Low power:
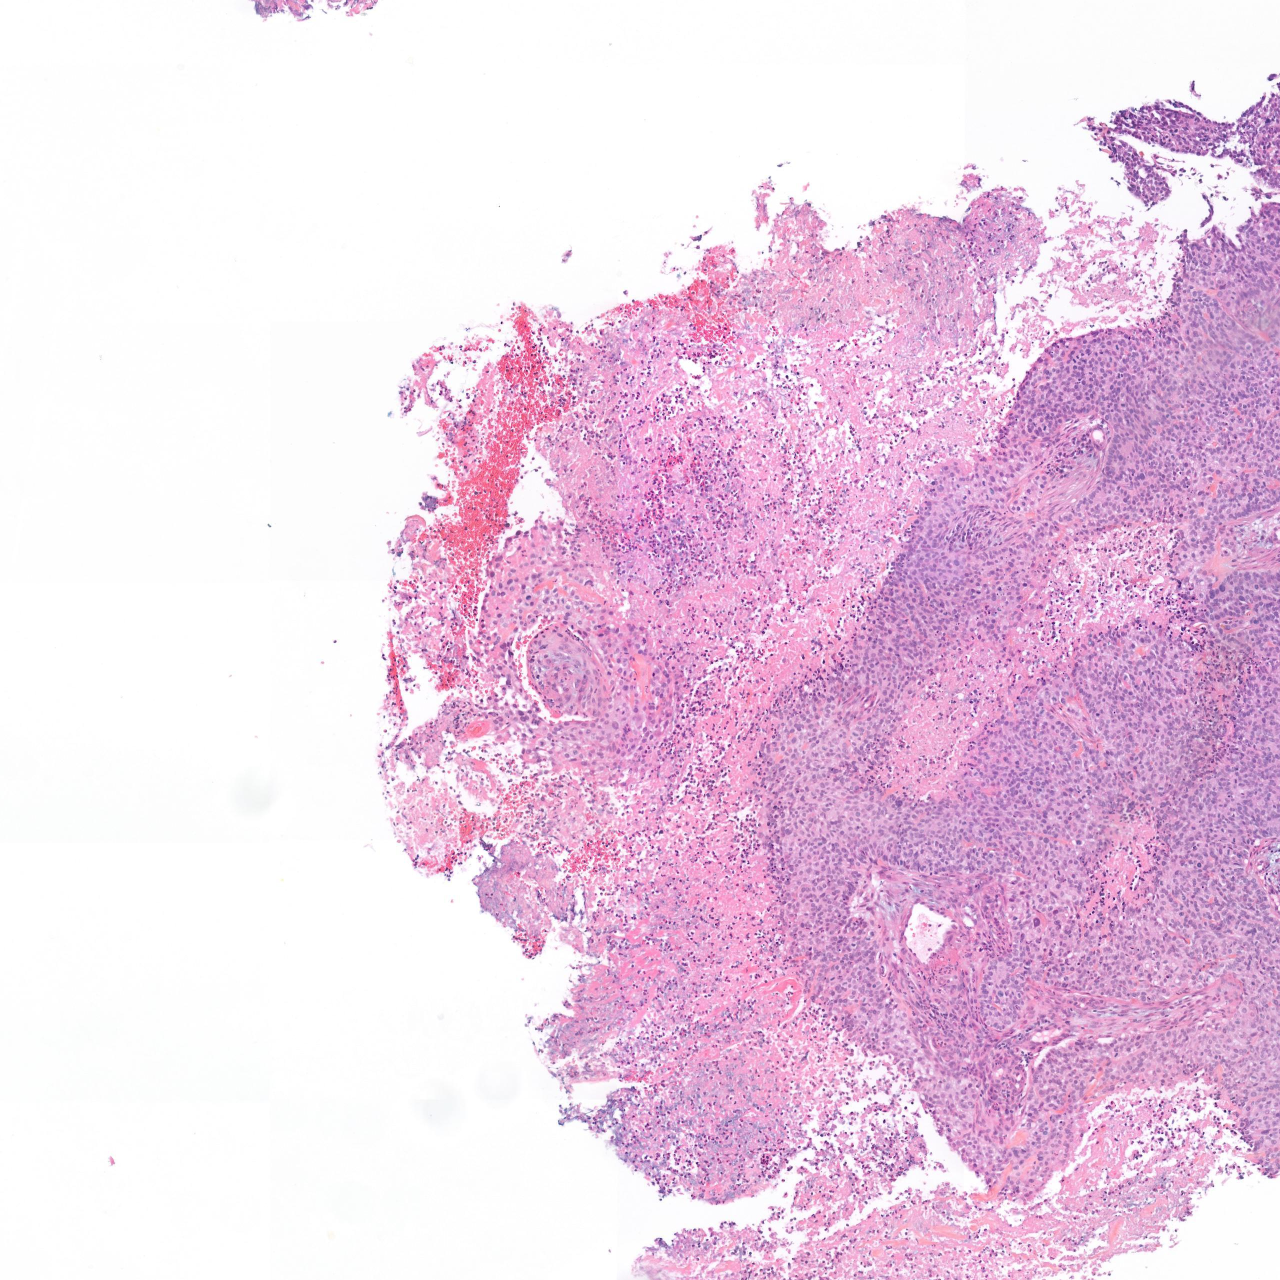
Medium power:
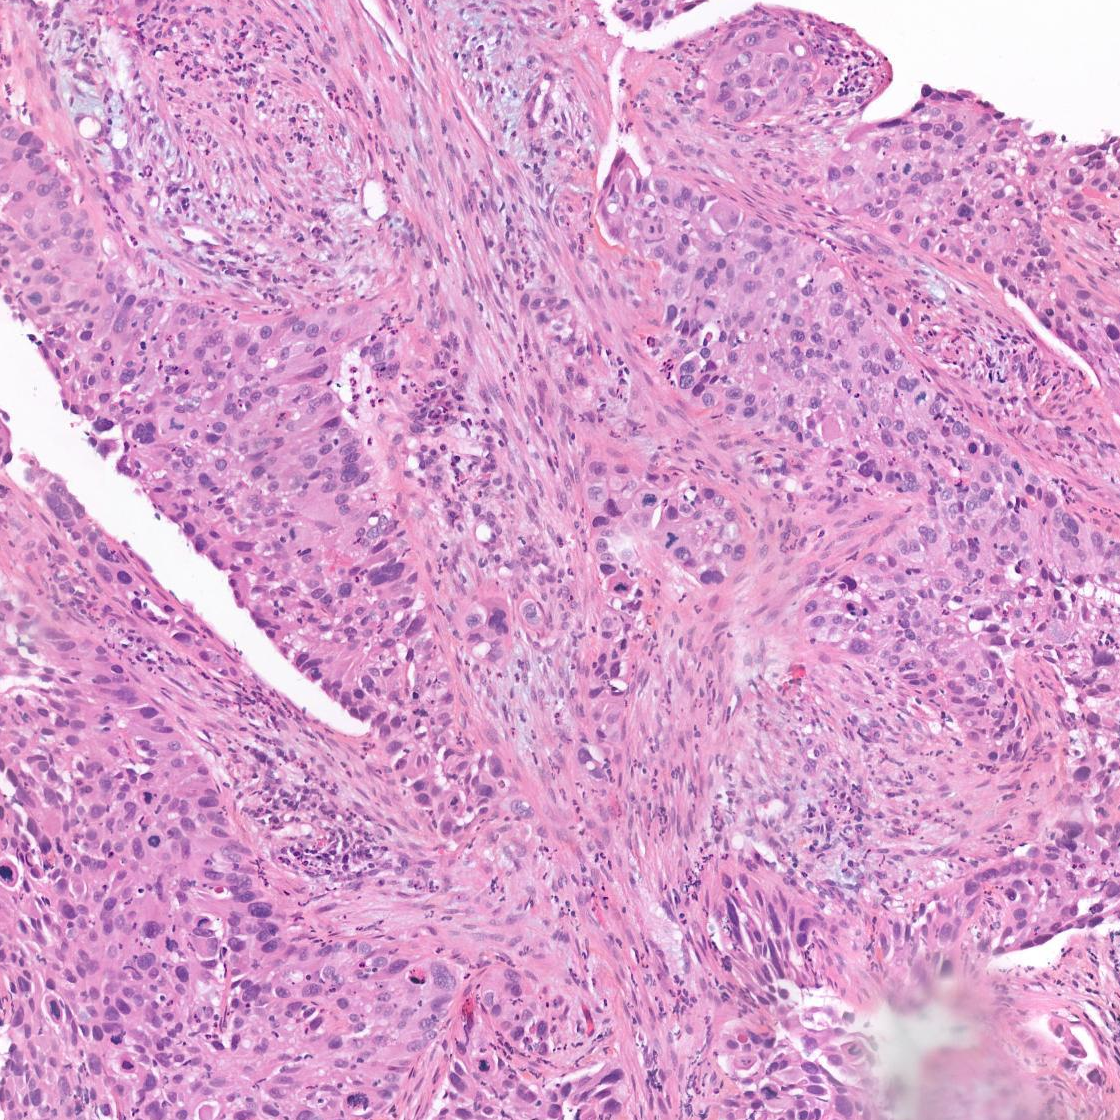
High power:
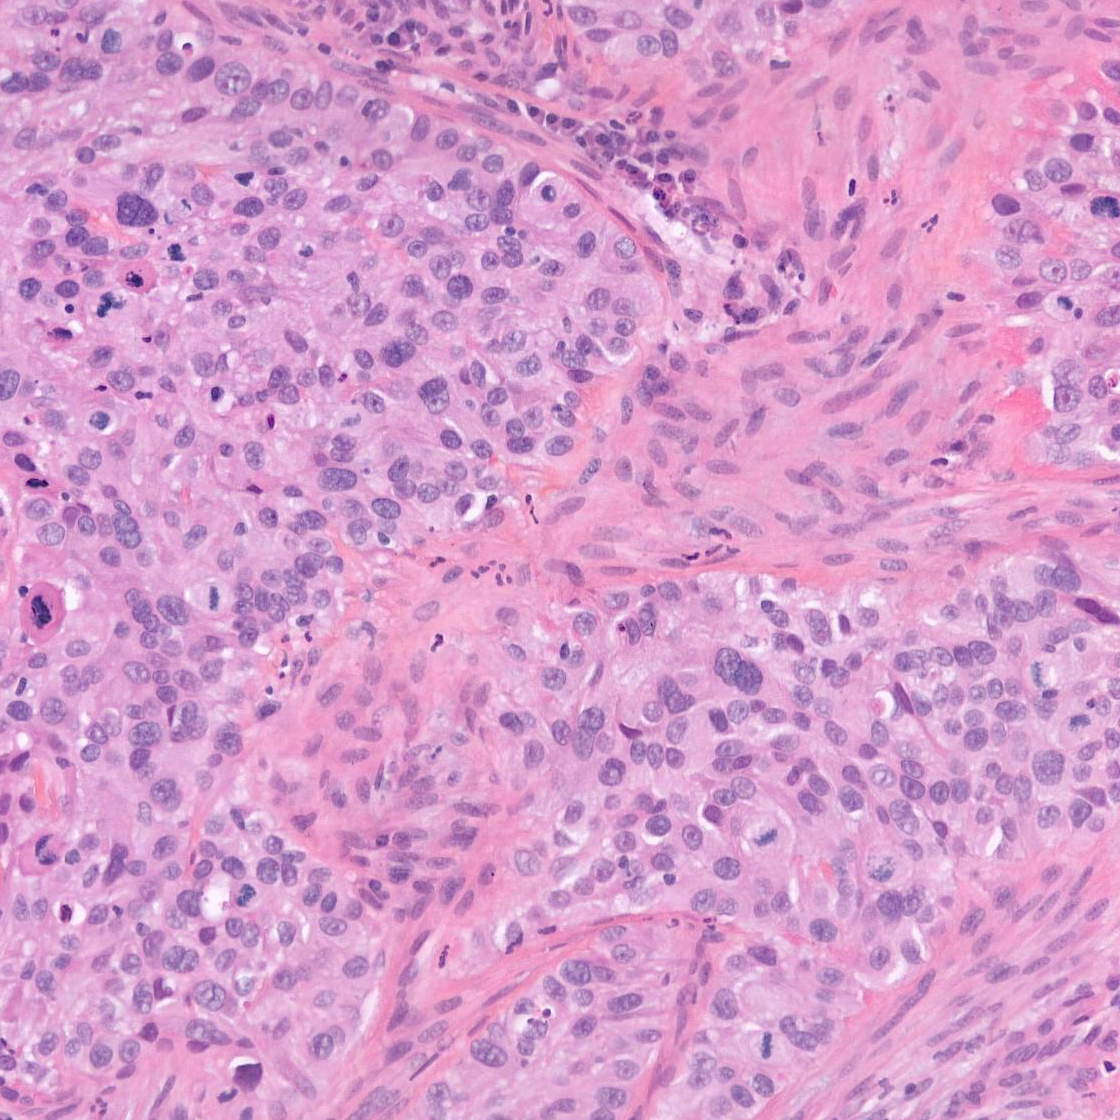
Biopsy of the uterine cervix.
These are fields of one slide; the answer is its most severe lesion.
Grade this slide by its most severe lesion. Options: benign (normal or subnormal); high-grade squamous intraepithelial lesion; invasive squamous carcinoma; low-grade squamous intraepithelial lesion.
Invasive squamous carcinoma.